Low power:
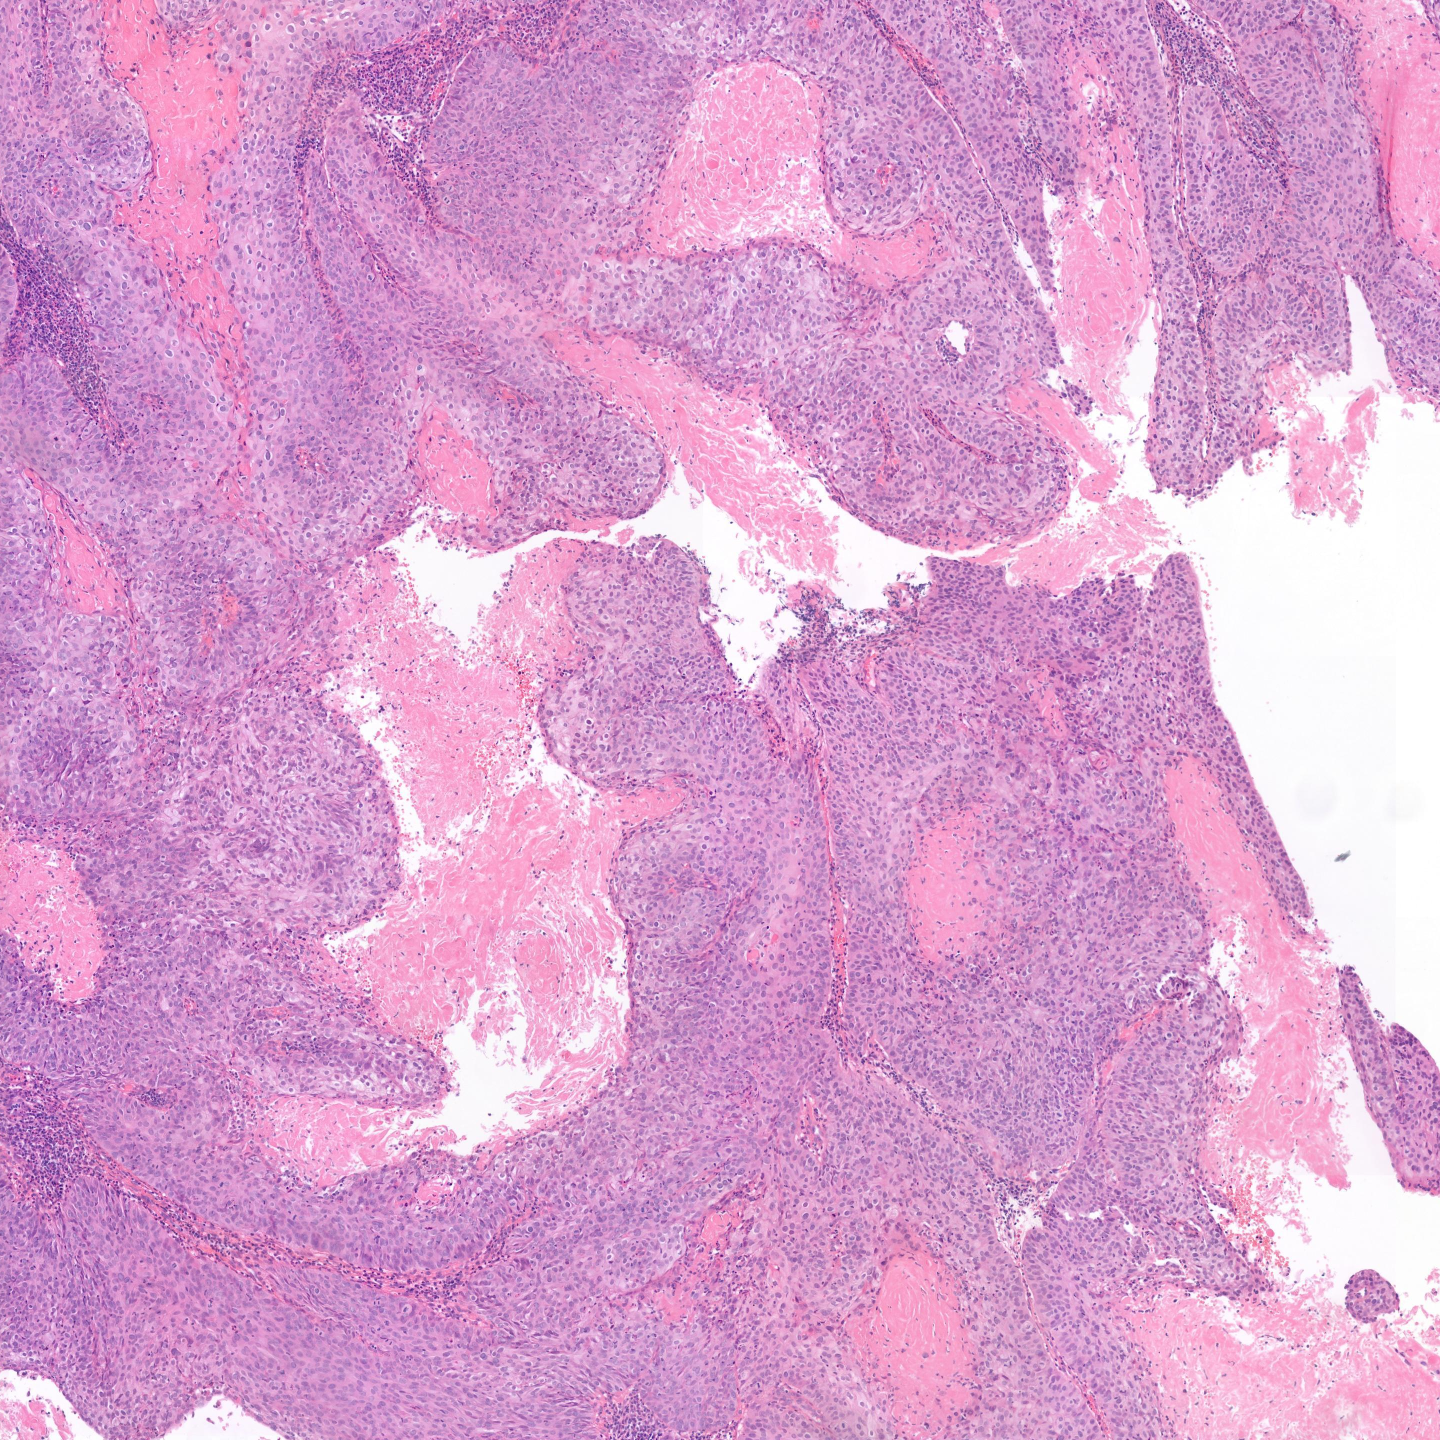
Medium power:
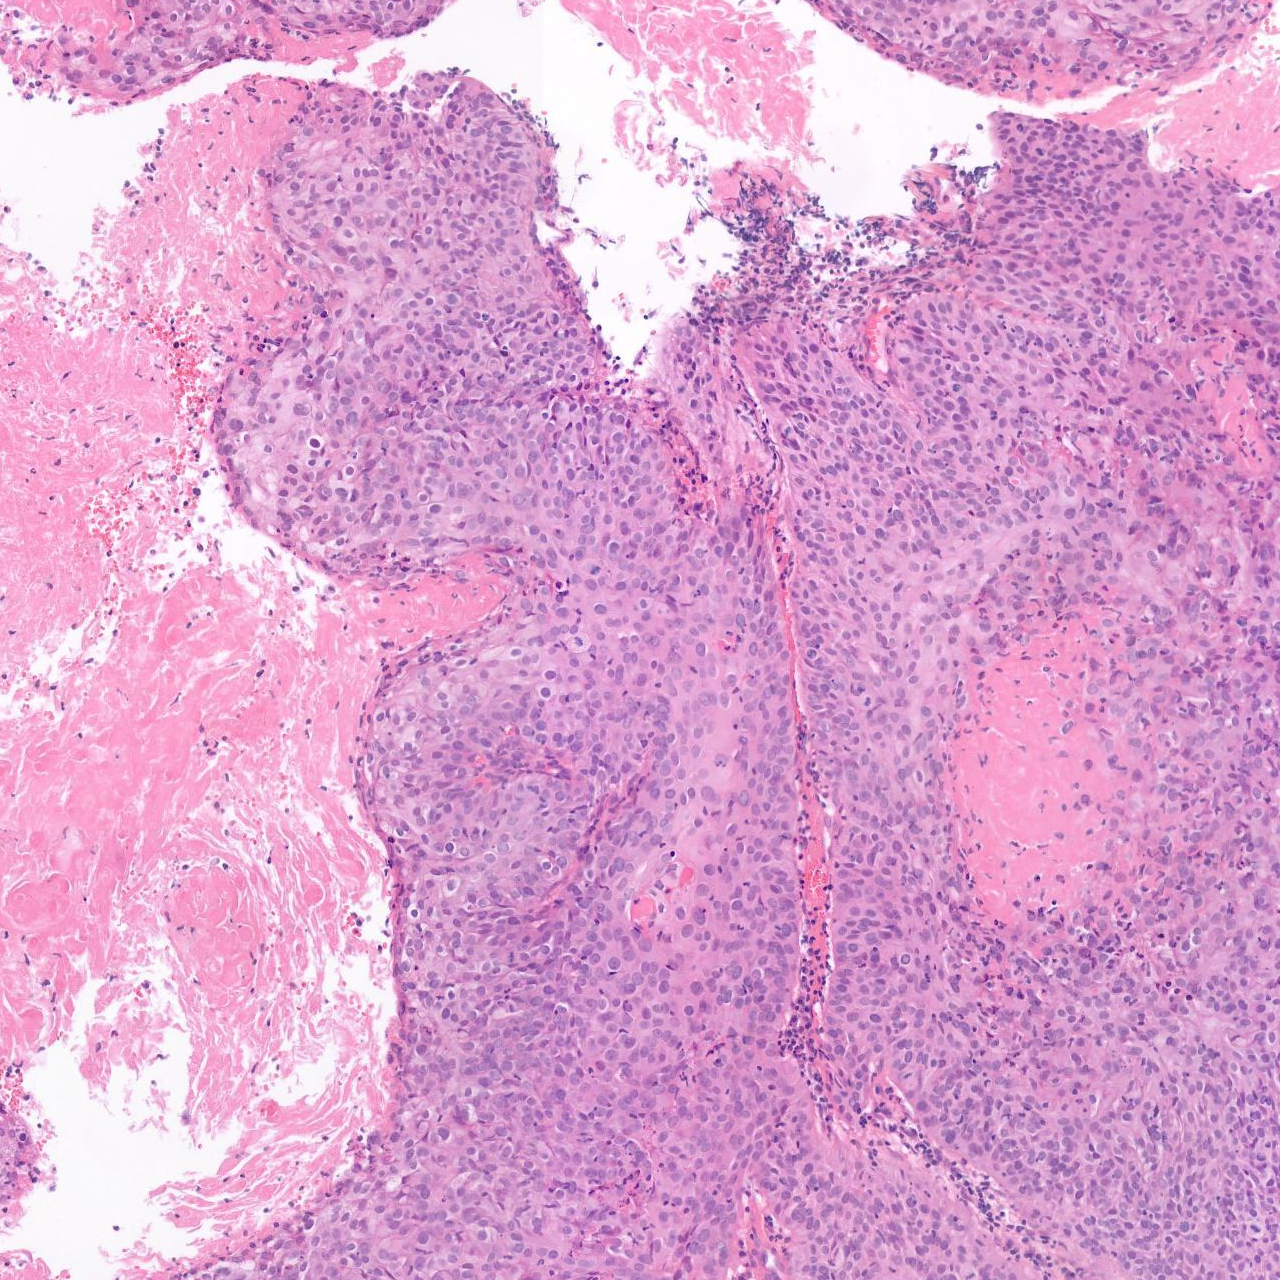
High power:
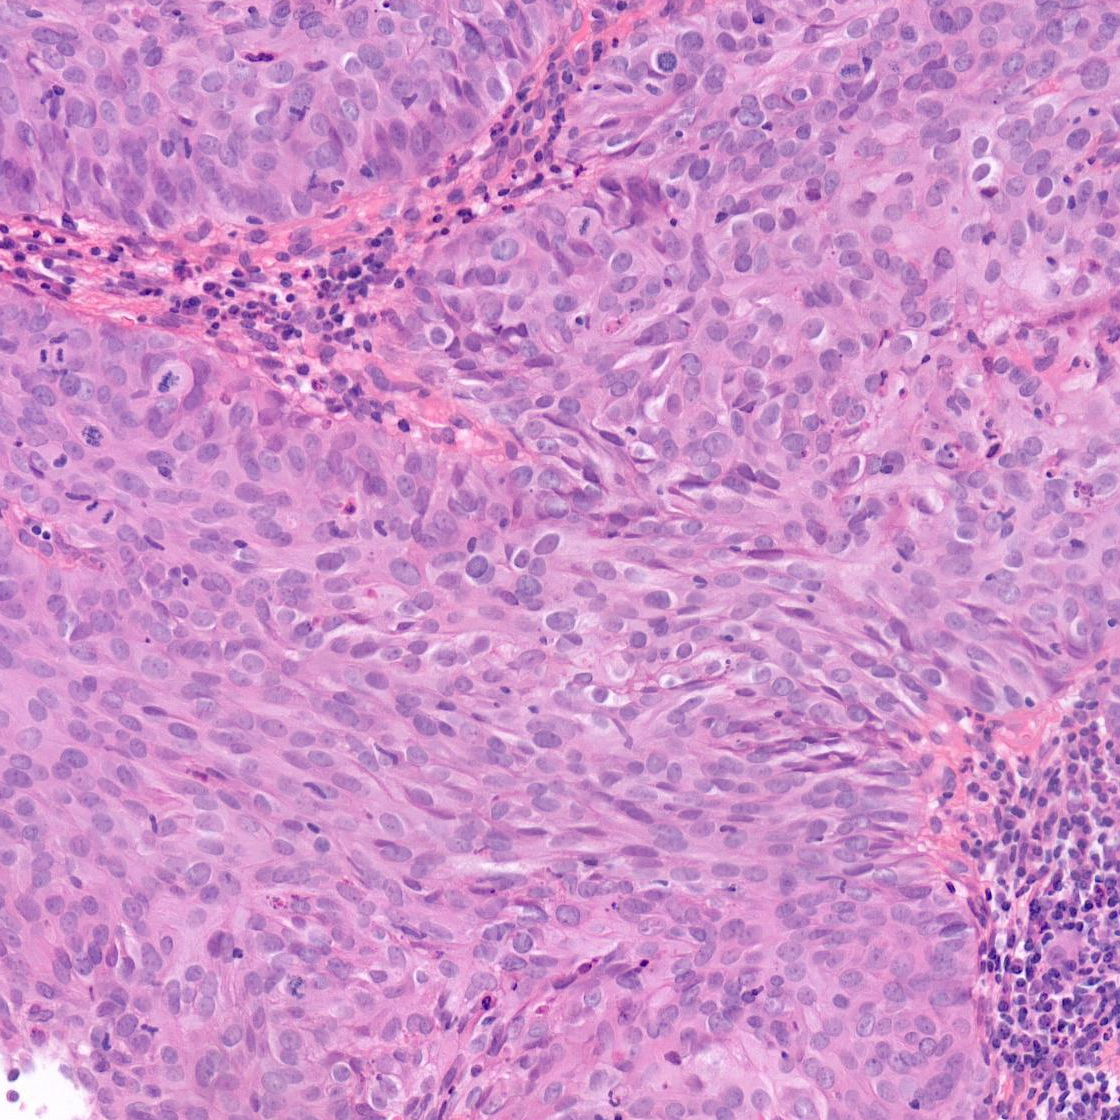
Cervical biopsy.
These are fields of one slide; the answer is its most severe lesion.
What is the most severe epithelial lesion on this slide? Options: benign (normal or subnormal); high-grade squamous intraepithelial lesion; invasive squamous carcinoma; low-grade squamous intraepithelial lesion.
Invasive squamous carcinoma.